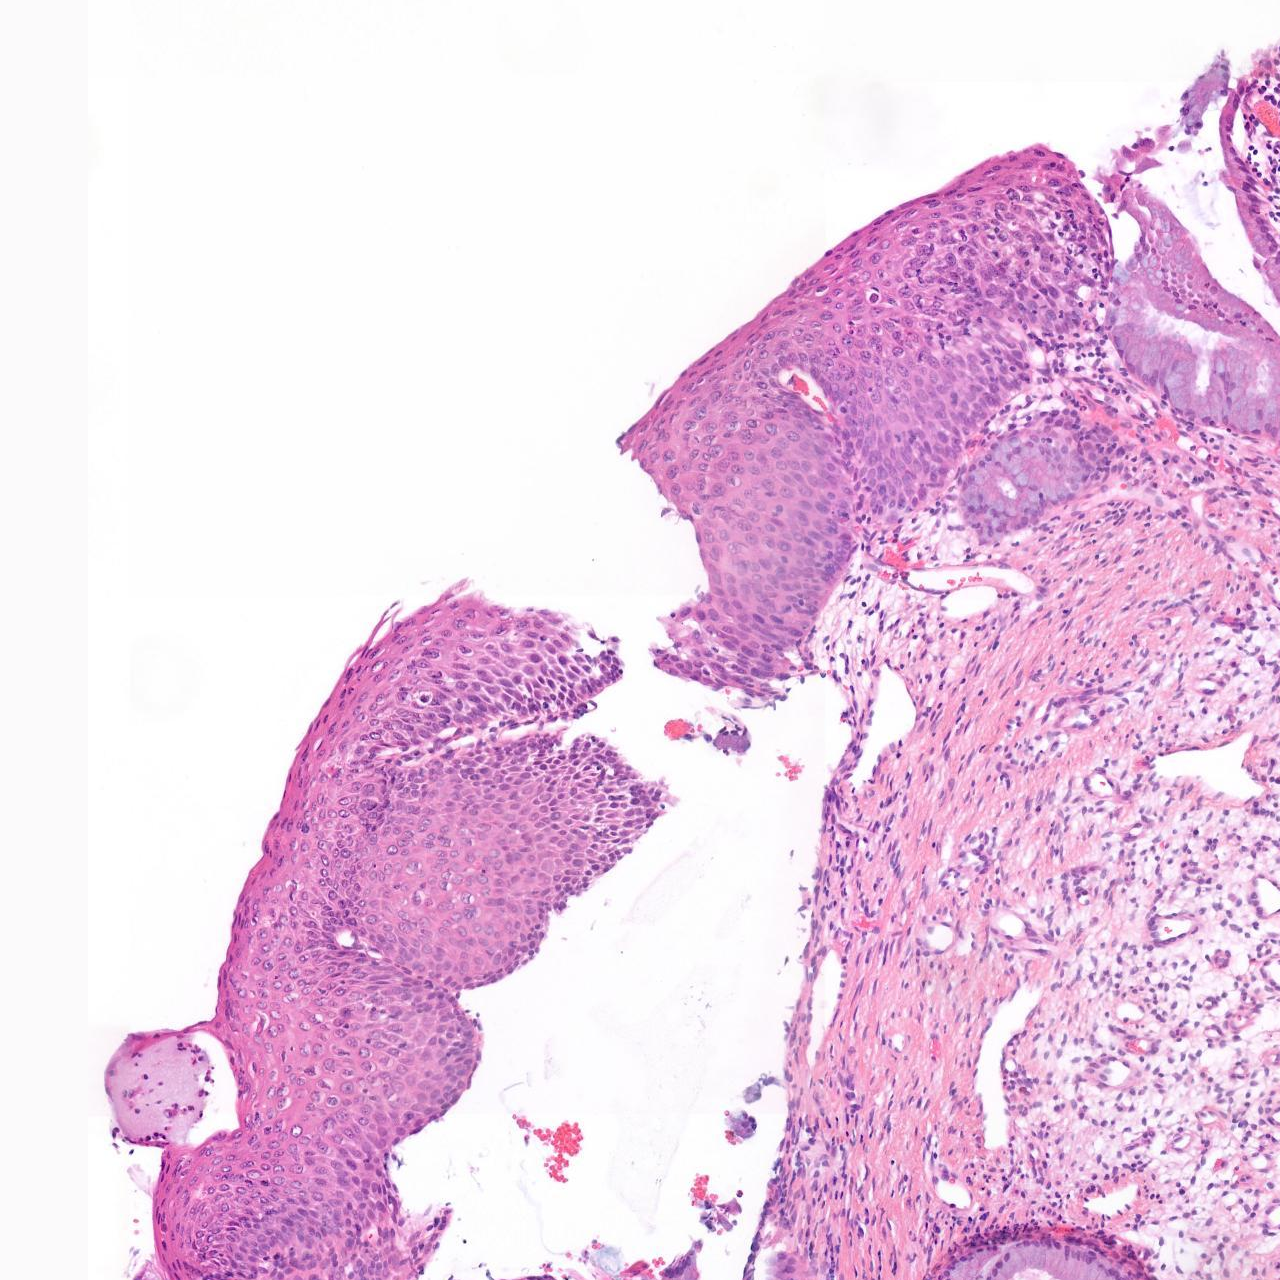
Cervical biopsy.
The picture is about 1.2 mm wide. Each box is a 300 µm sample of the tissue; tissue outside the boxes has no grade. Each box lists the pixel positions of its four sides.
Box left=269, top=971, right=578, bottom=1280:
HSIL (high-grade squamous intraepithelial lesion).
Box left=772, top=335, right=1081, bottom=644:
HSIL (high-grade squamous intraepithelial lesion).
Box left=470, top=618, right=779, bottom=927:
HSIL (high-grade squamous intraepithelial lesion).